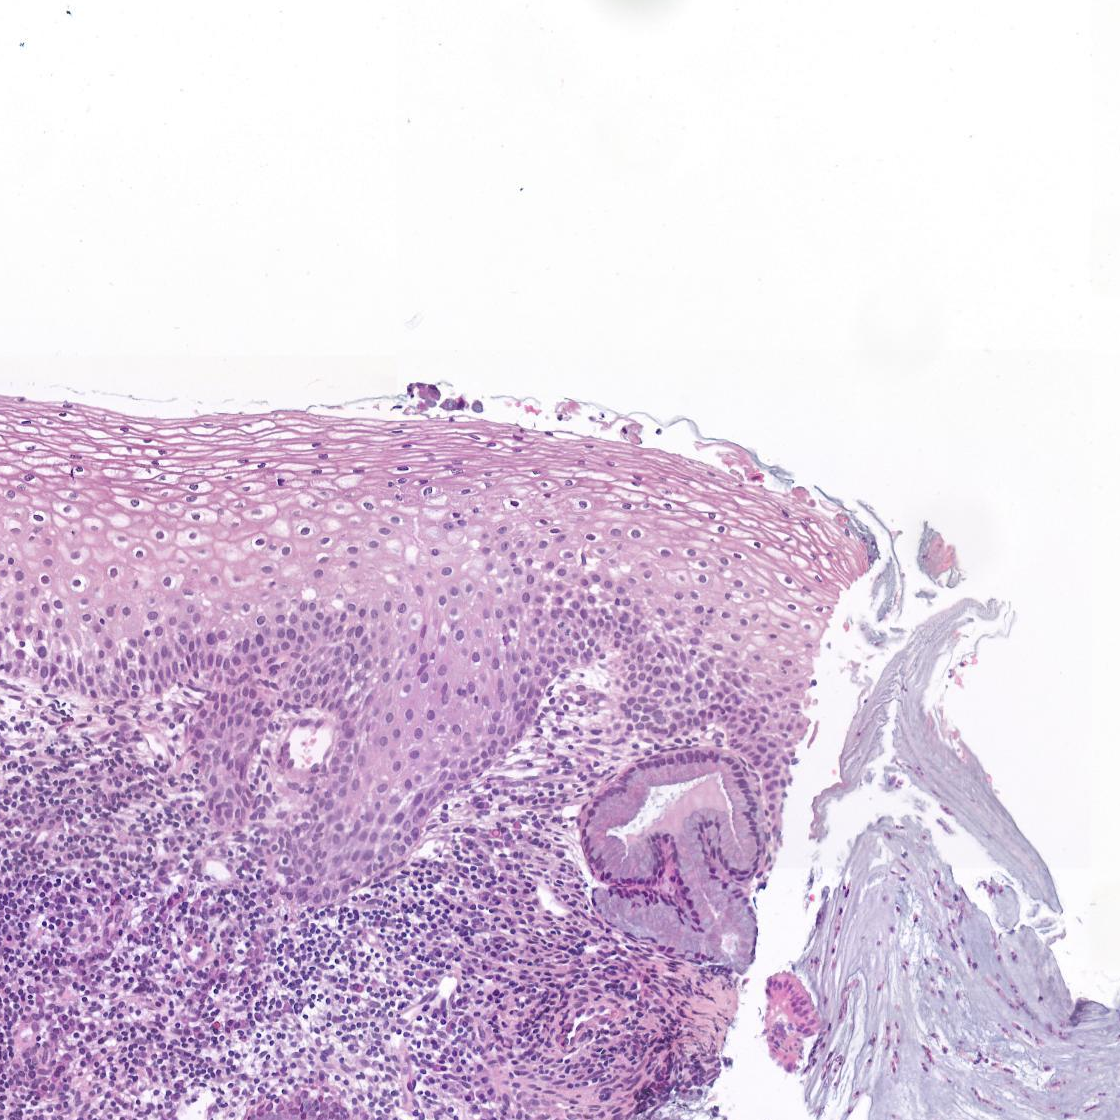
Cervical biopsy.
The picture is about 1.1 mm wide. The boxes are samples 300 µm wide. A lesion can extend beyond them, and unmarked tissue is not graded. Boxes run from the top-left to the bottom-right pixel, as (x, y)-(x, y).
Benign: (515, 489)-(824, 798)